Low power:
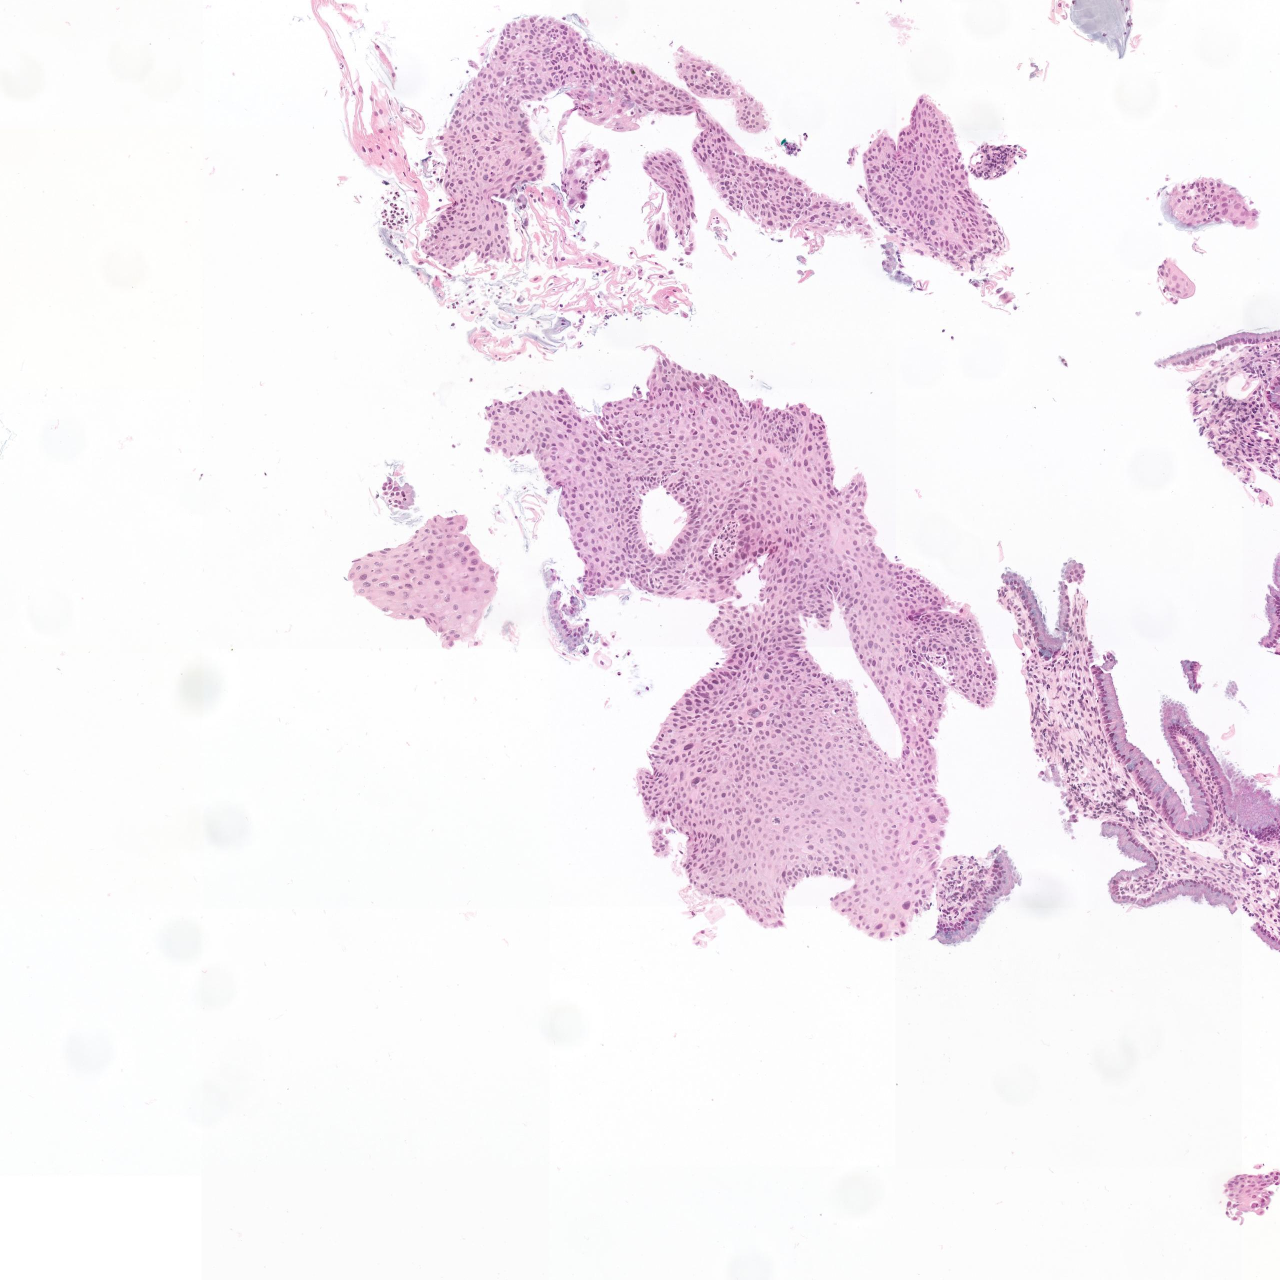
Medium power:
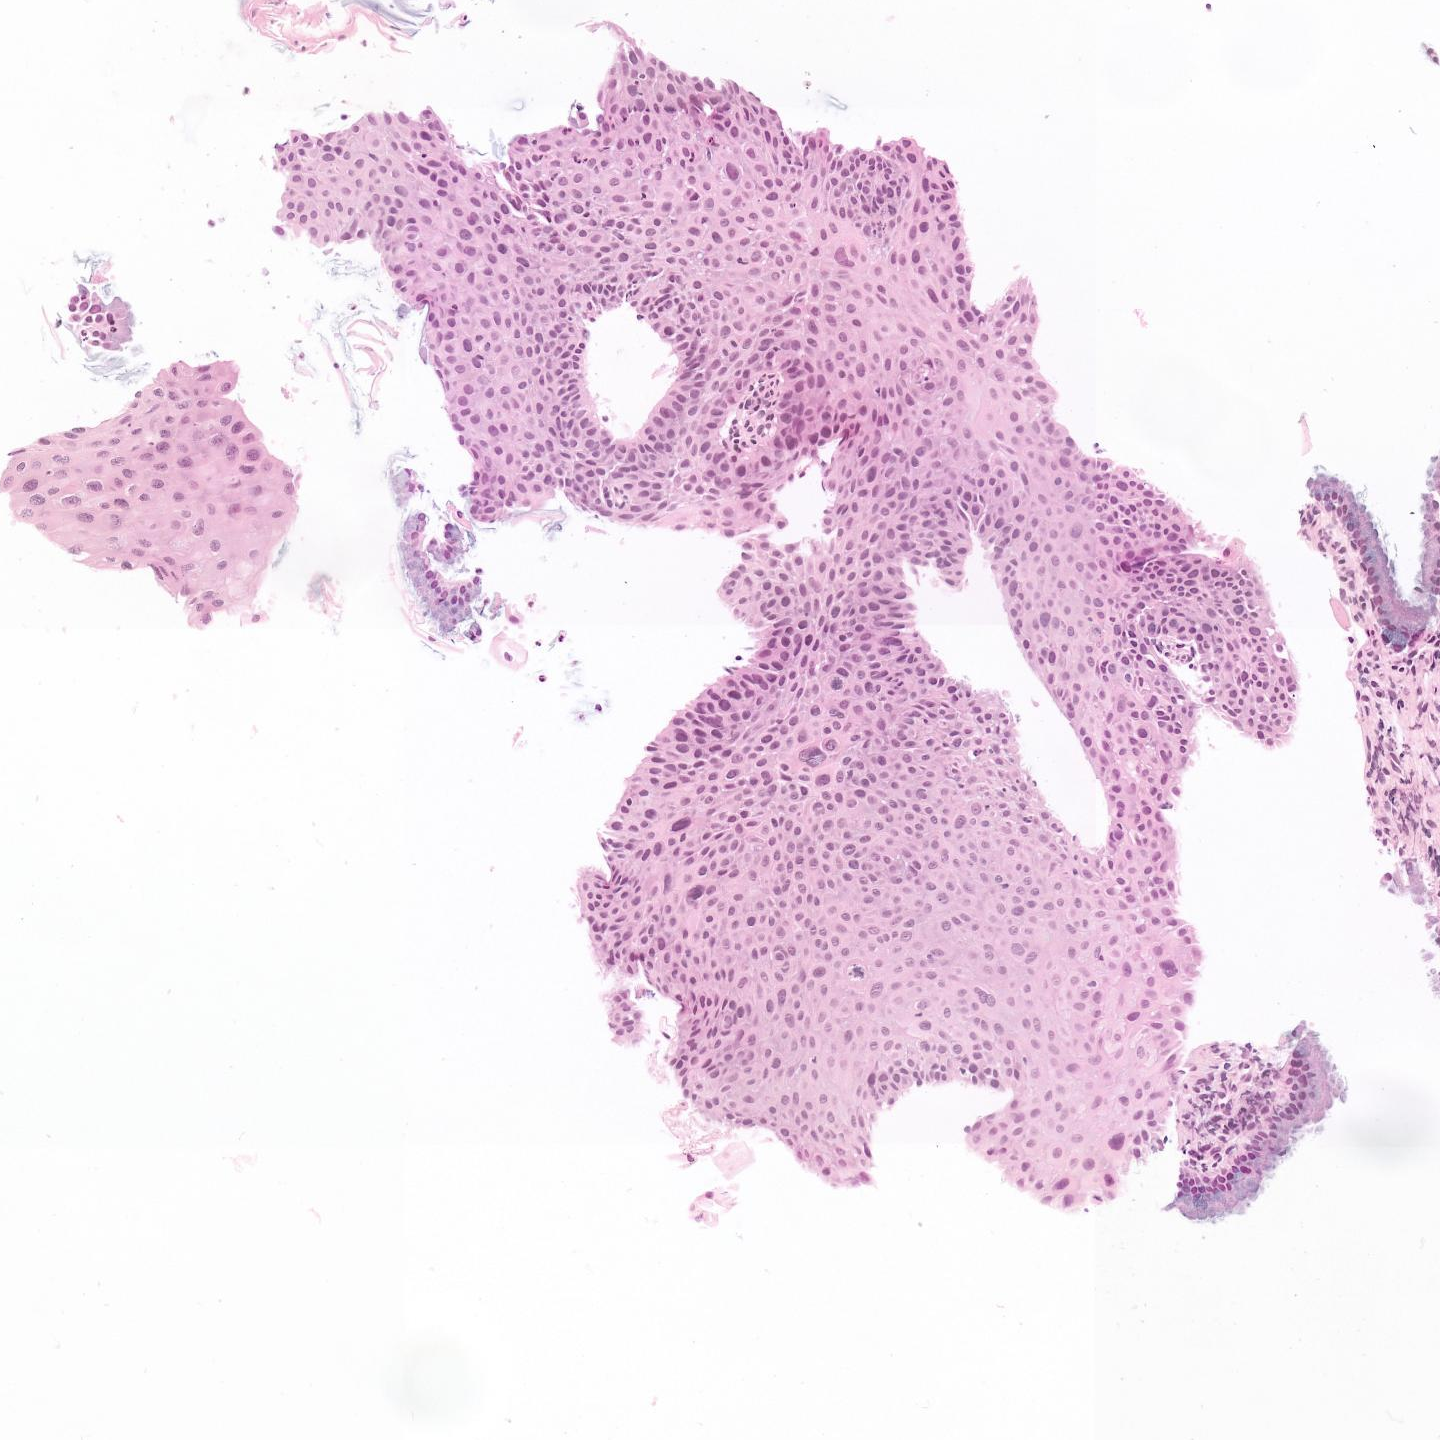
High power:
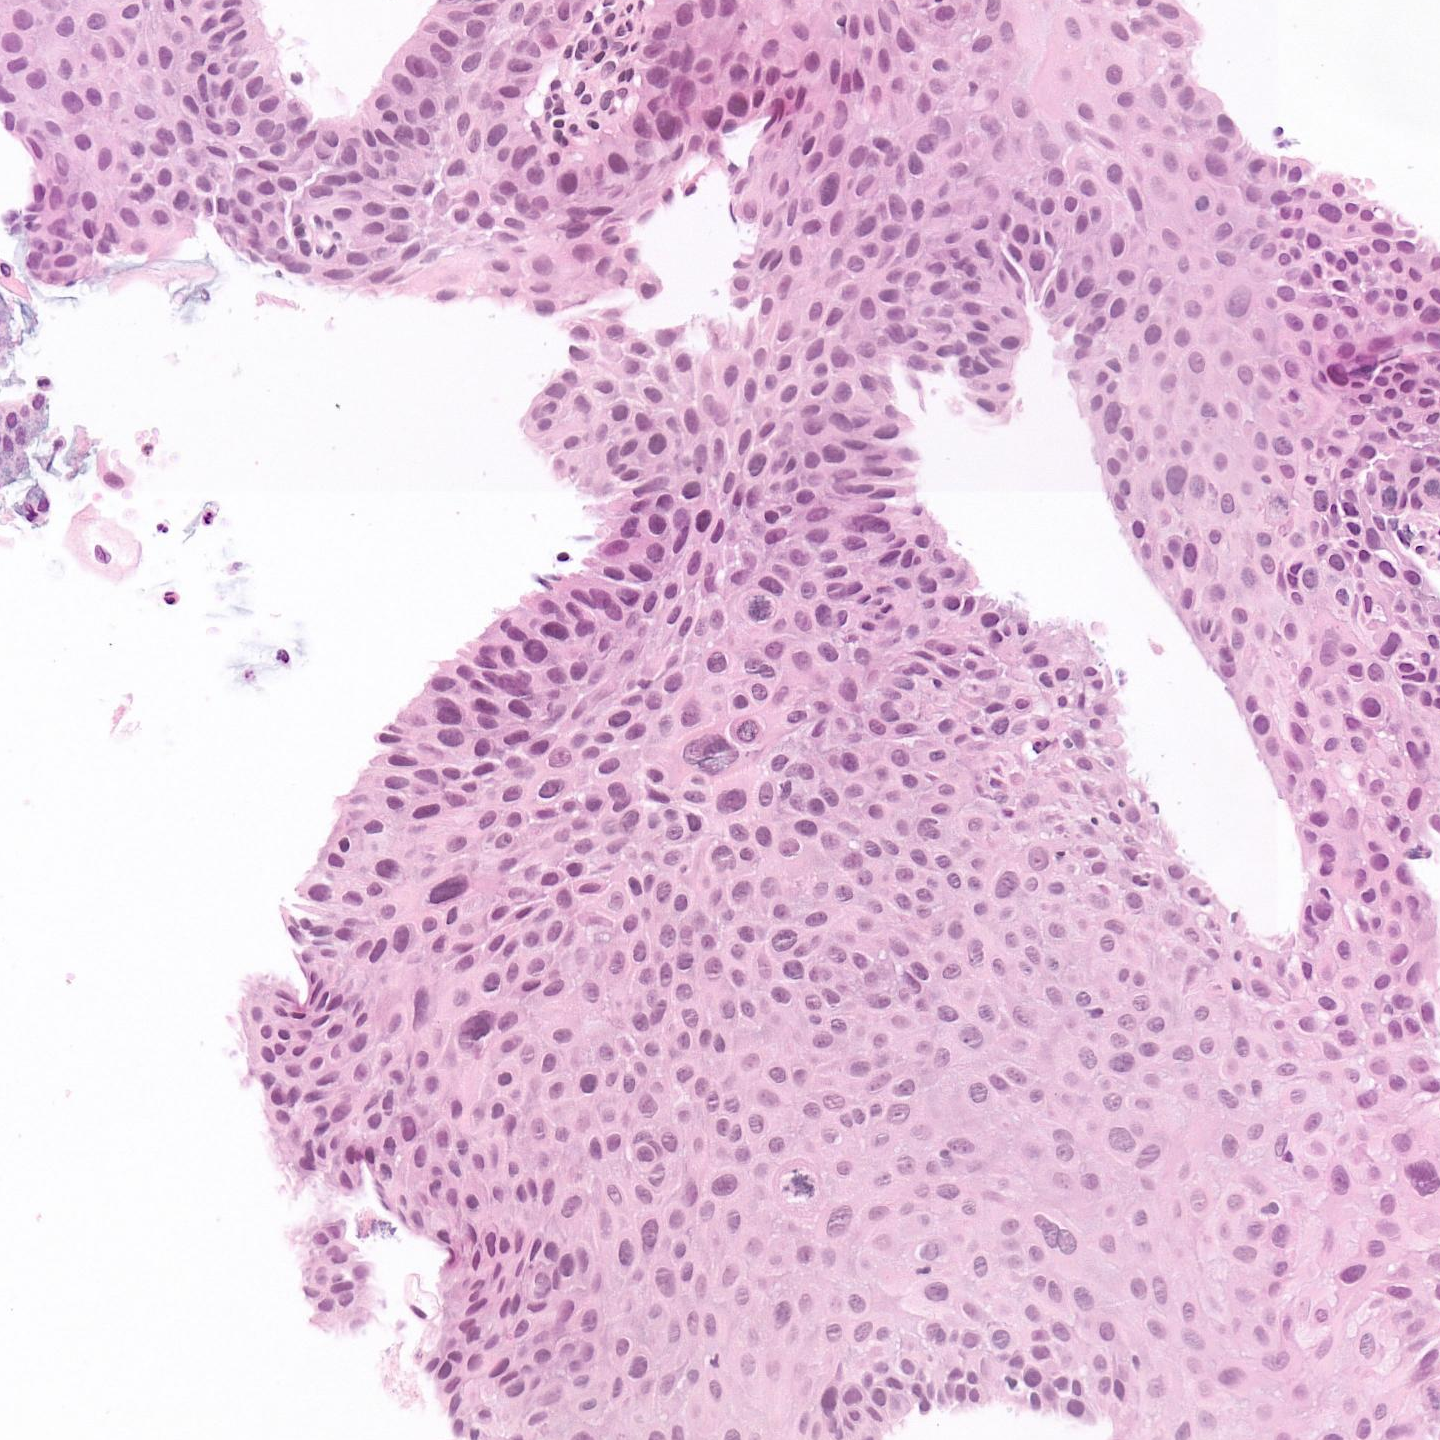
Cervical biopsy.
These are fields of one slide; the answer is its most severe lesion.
Most severe finding on the slide: LSIL (low-grade squamous intraepithelial lesion).